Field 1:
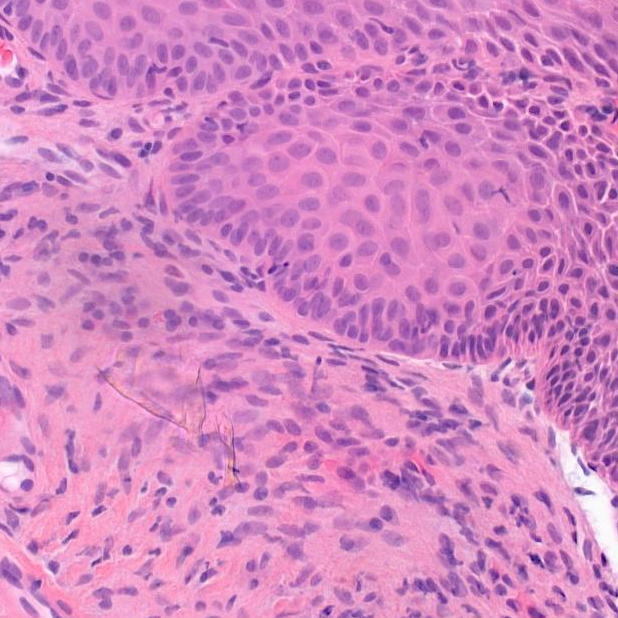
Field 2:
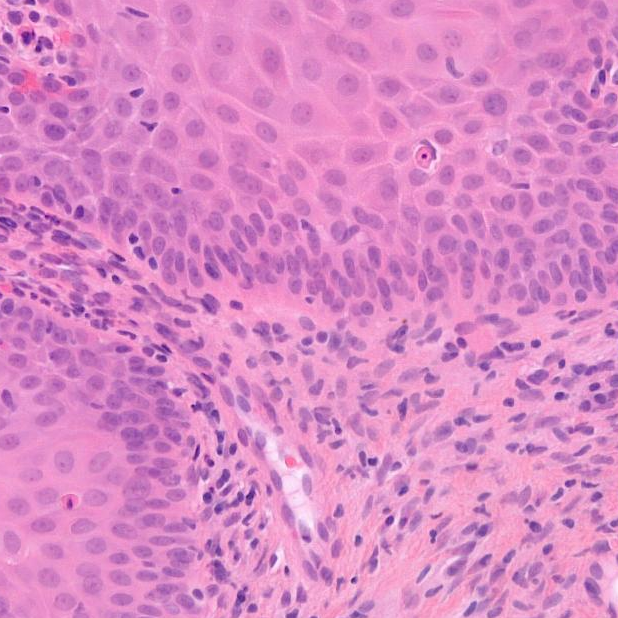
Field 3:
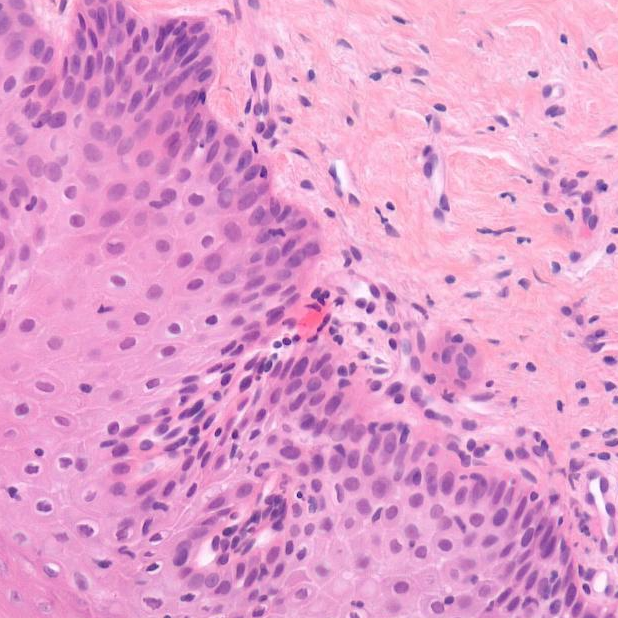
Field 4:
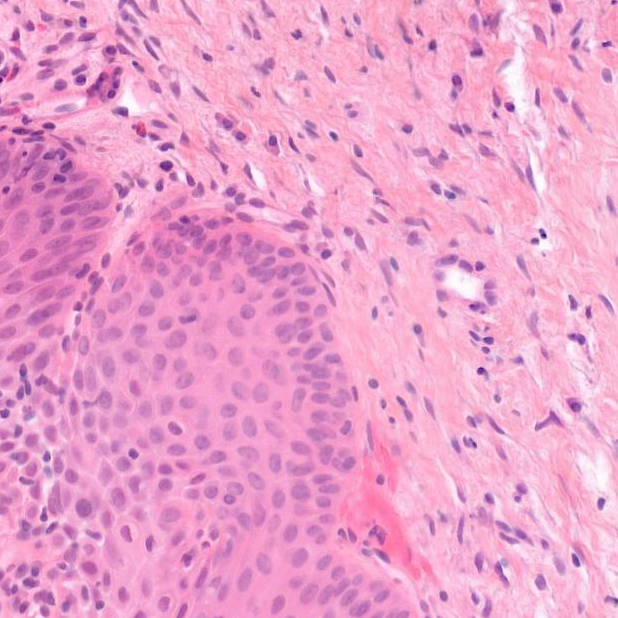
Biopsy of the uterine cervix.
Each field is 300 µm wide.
Field 1: benign (normal or subnormal).
Field 2: benign (normal or subnormal).
Field 3: benign (normal or subnormal).
Field 4: benign (normal or subnormal).